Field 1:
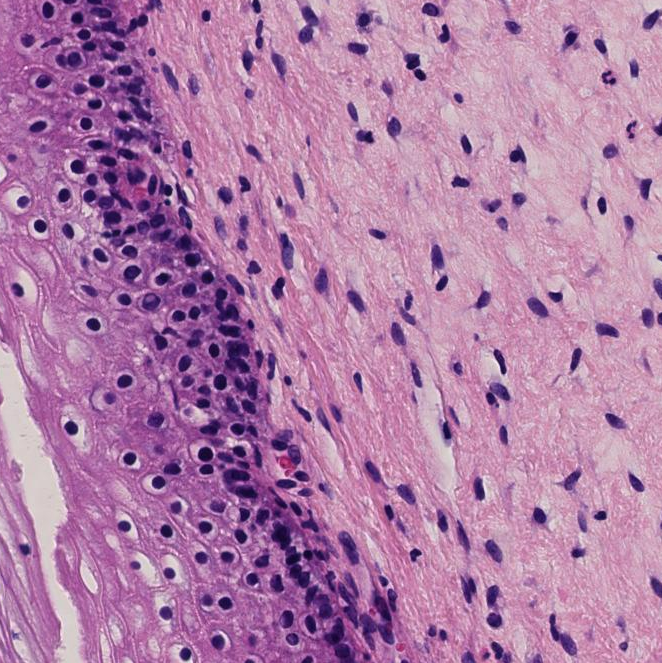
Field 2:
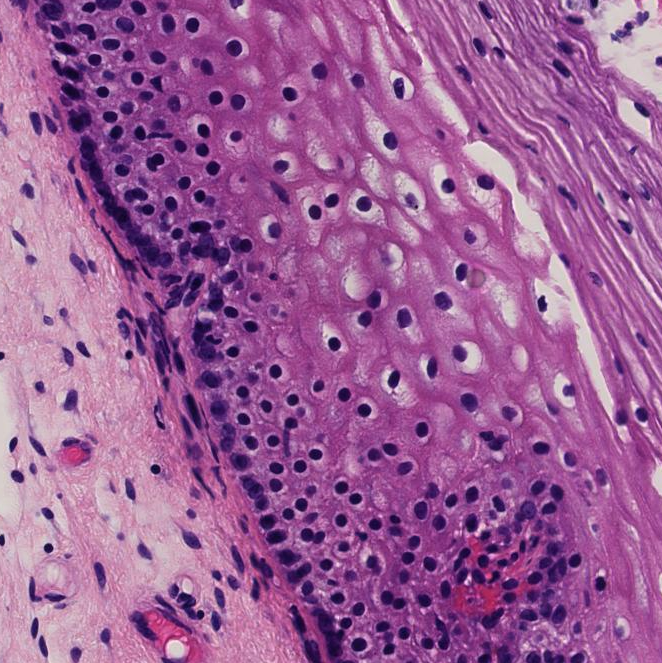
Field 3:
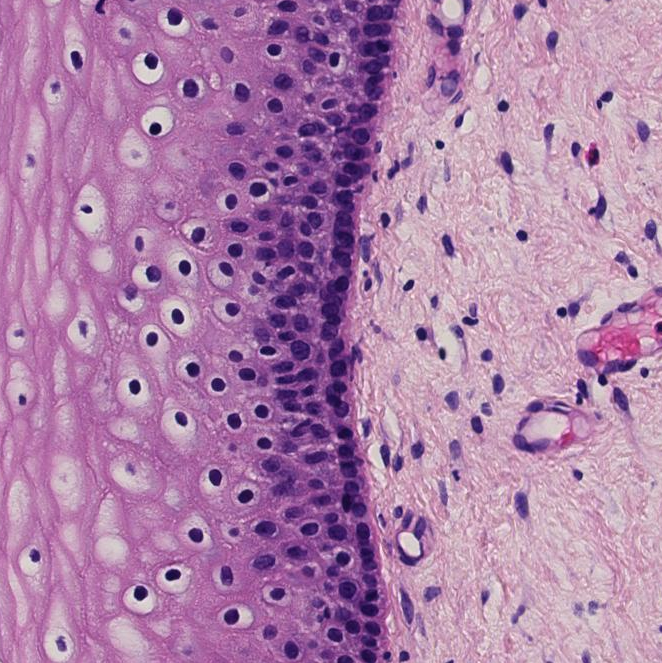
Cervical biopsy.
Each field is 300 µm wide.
Field 1: benign.
Field 2: benign.
Field 3: benign.